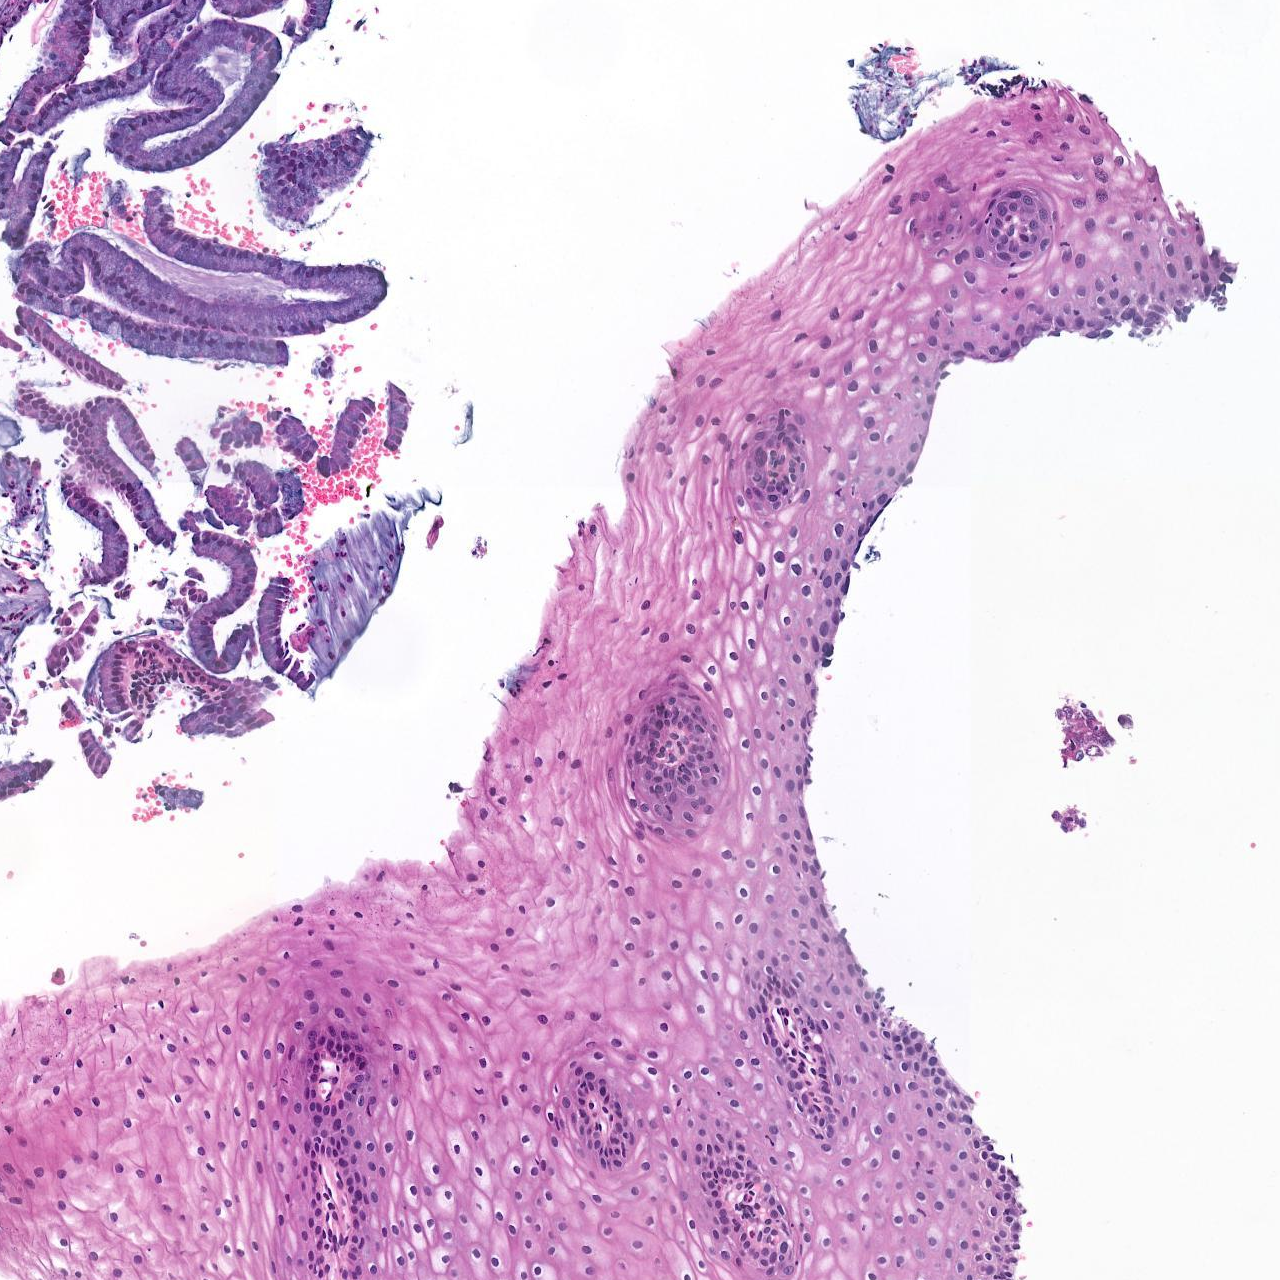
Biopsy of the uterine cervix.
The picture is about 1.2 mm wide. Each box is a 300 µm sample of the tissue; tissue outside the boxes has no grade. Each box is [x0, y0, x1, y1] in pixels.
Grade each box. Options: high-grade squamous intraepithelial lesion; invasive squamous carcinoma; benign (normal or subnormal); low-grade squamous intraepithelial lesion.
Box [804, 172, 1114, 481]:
Benign (normal or subnormal).
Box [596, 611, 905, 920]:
Benign (normal or subnormal).
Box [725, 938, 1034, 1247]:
Benign (normal or subnormal).
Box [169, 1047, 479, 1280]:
Benign (normal or subnormal).